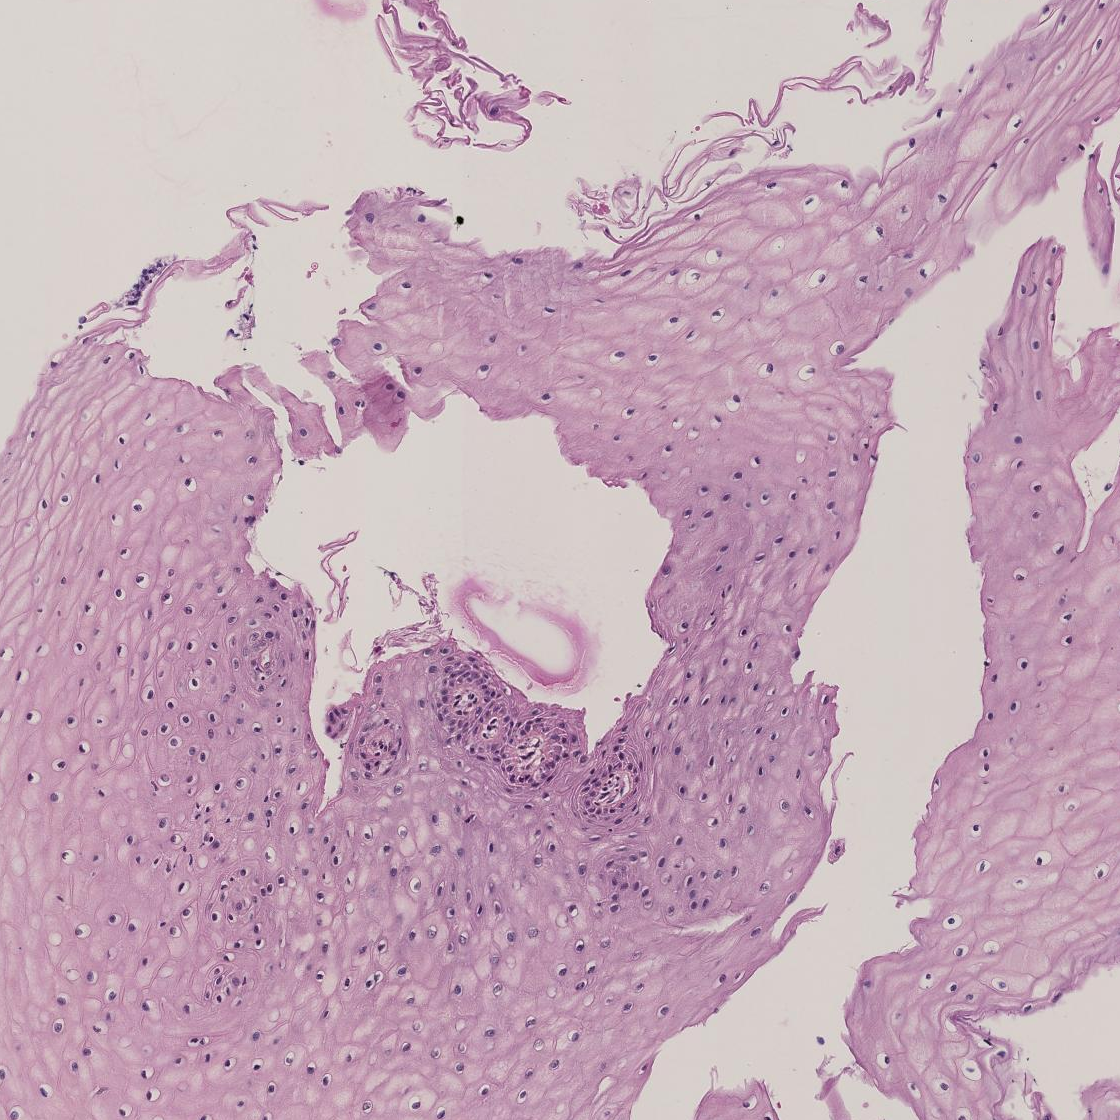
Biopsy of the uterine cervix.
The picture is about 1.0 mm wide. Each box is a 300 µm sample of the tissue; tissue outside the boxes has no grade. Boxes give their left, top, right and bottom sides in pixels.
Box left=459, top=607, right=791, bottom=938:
Benign (normal or subnormal).
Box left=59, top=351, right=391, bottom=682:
Benign (normal or subnormal).